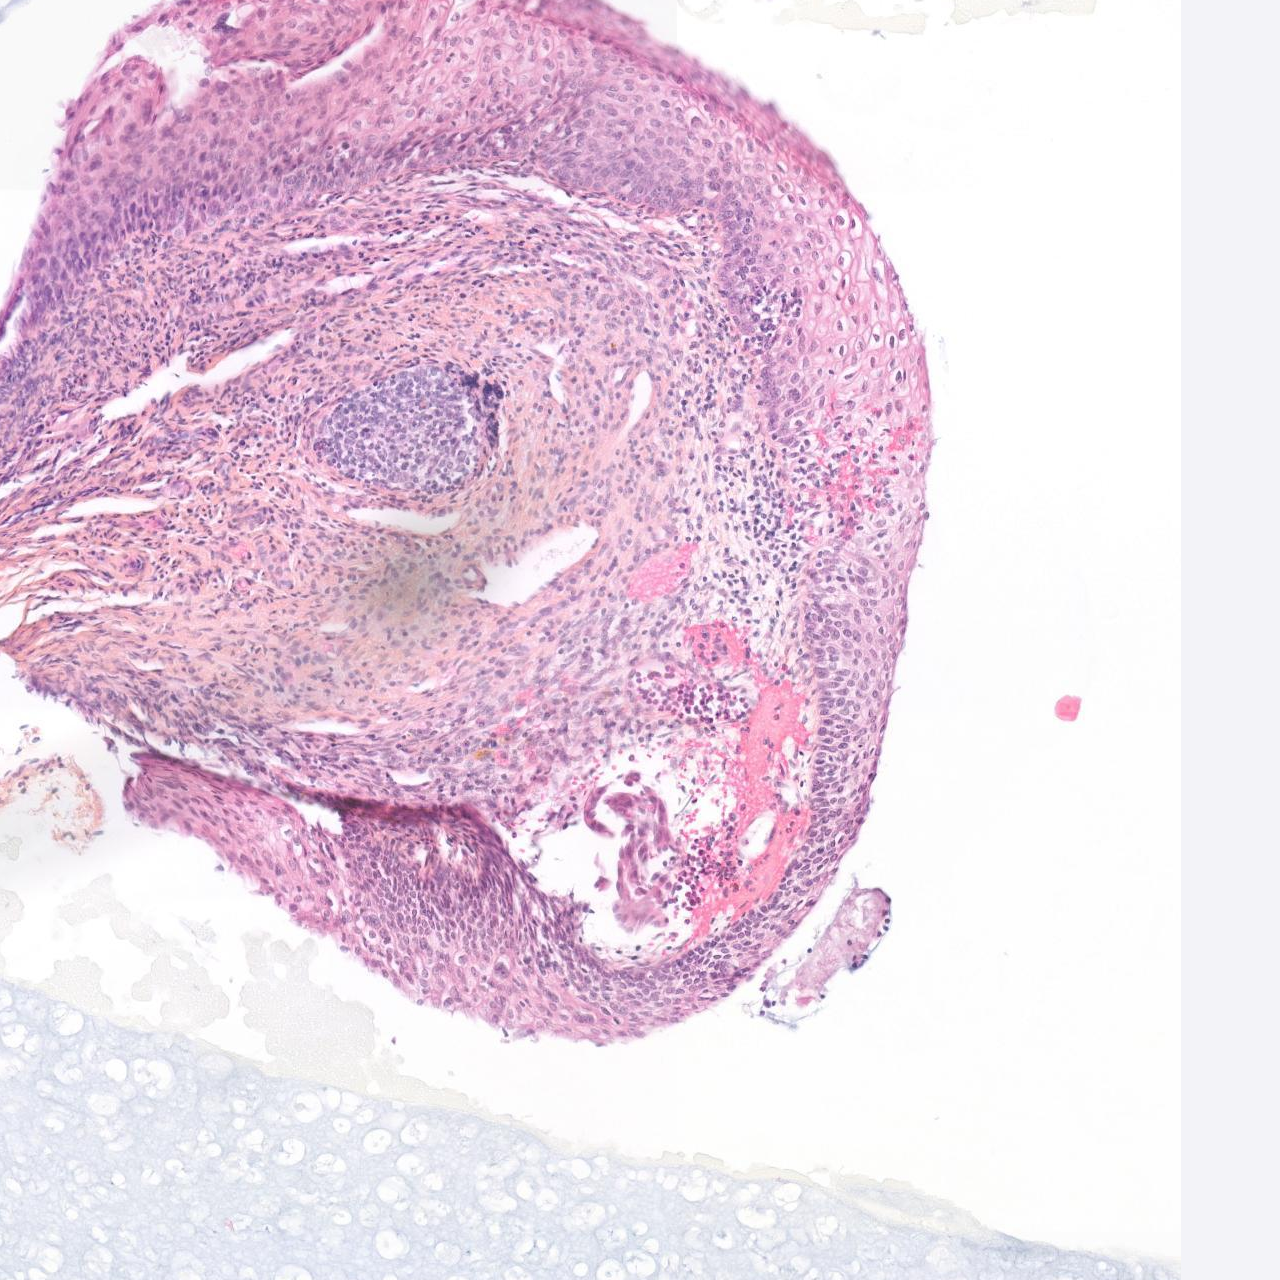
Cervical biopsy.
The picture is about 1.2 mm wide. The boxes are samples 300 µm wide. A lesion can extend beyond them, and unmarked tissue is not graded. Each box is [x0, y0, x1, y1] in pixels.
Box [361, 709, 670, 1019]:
Low-grade squamous intraepithelial lesion.
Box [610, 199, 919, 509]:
Low-grade squamous intraepithelial lesion.
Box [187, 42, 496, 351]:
Low-grade squamous intraepithelial lesion.